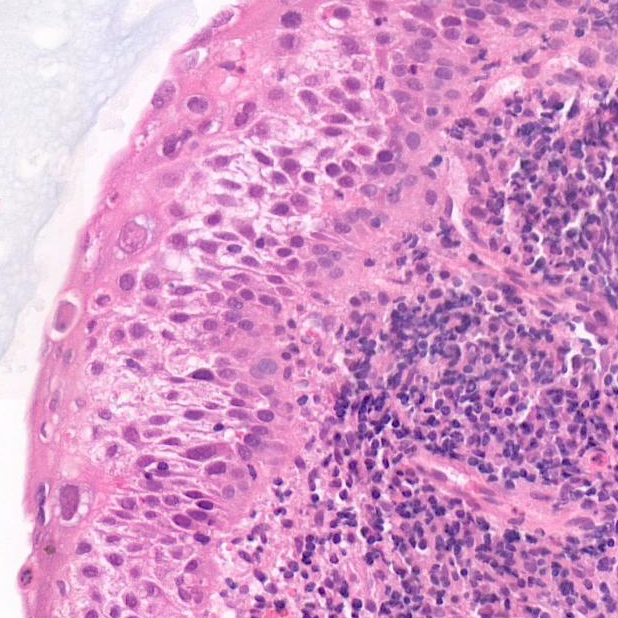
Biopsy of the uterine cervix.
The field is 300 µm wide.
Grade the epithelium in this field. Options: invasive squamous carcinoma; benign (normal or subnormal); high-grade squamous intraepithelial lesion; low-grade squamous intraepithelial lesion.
Low-grade squamous intraepithelial lesion.